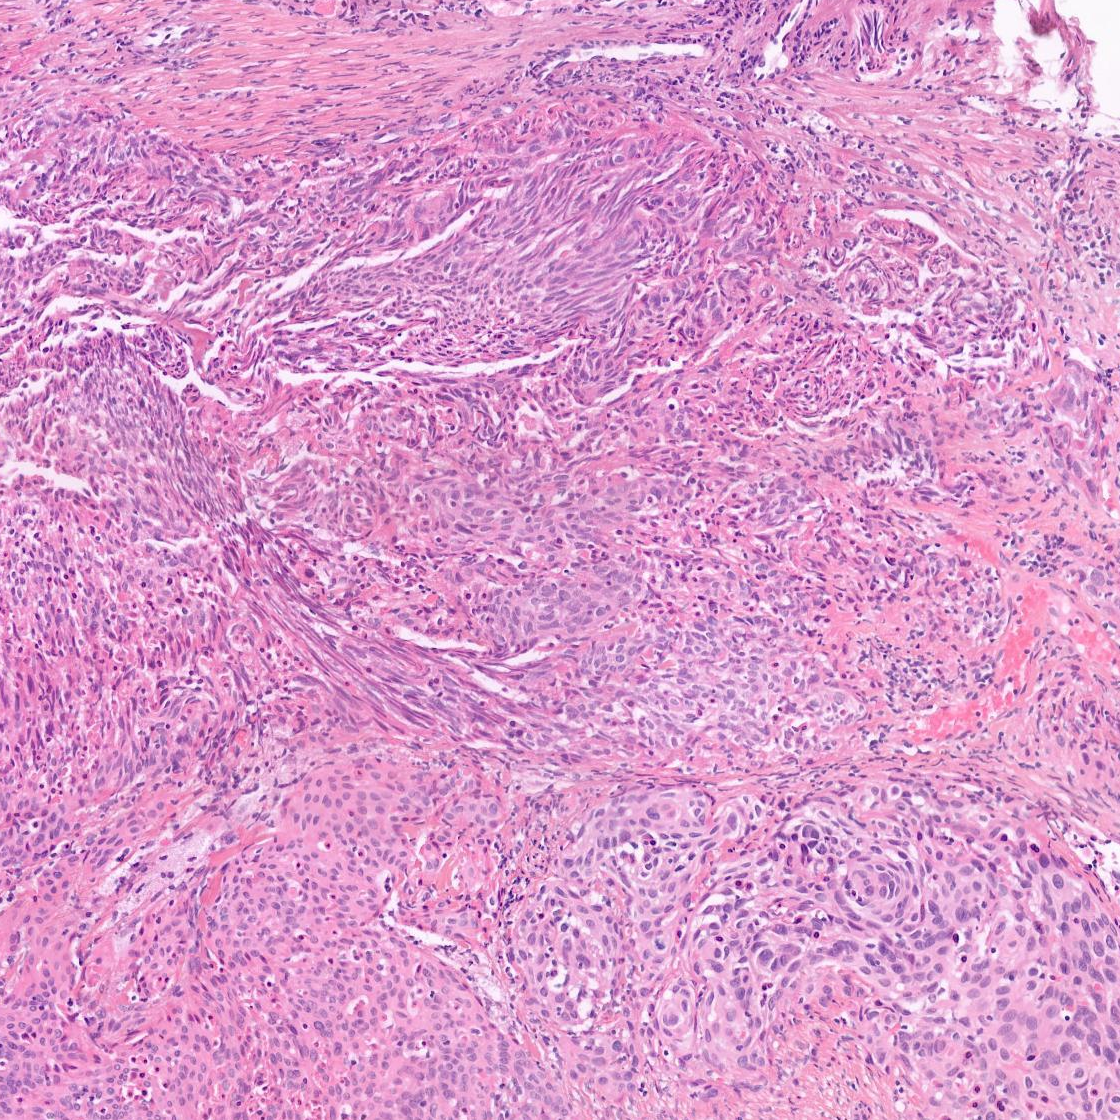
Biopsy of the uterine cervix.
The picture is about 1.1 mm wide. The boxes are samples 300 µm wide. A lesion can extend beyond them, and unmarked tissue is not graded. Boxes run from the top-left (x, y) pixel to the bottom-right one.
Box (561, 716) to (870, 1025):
Invasive squamous carcinoma.